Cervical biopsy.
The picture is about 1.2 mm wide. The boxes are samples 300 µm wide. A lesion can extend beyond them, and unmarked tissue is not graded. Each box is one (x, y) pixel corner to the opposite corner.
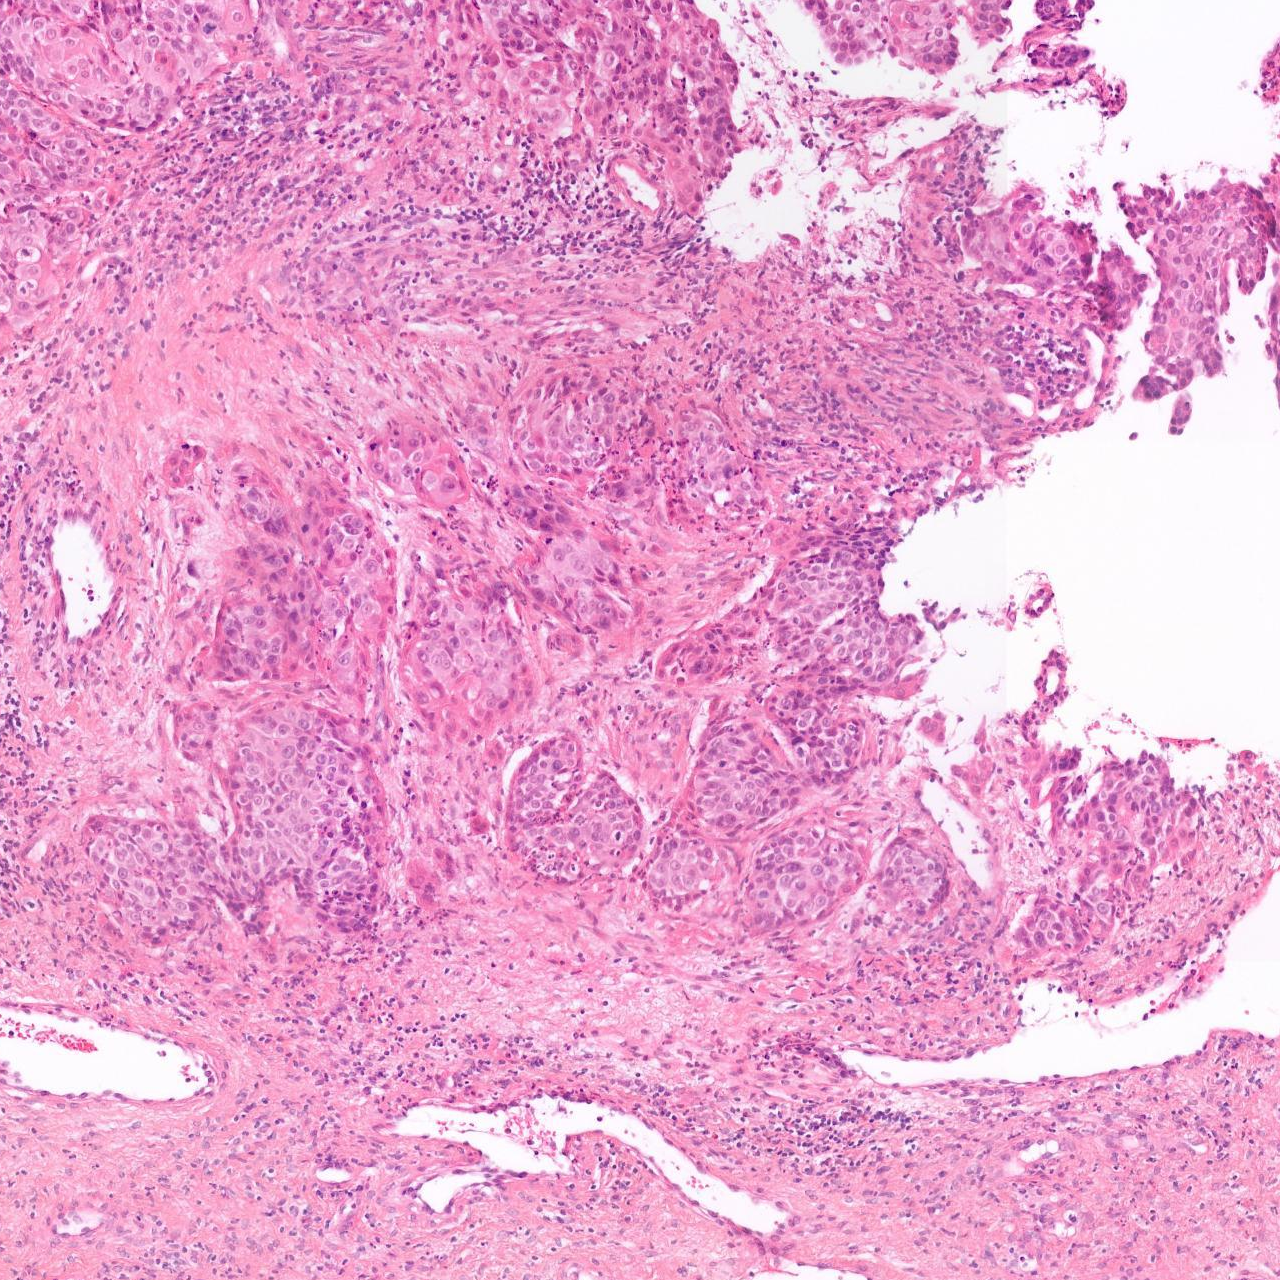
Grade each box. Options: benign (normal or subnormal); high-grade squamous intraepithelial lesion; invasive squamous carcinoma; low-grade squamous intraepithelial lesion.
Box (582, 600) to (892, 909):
Invasive squamous carcinoma.